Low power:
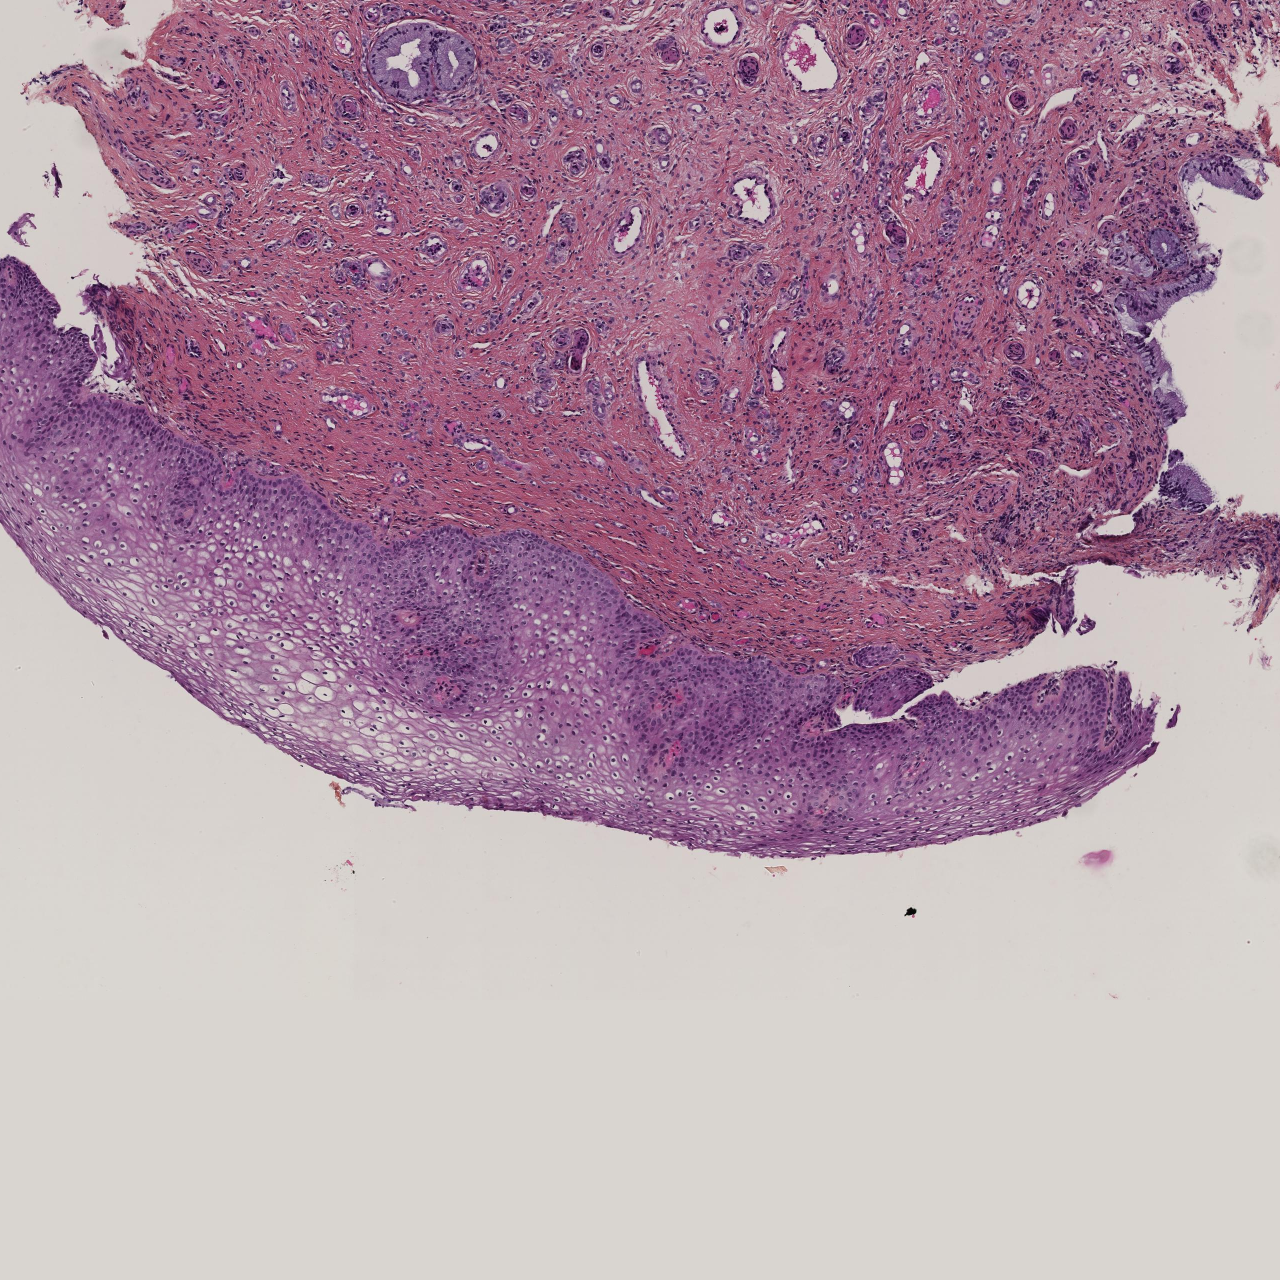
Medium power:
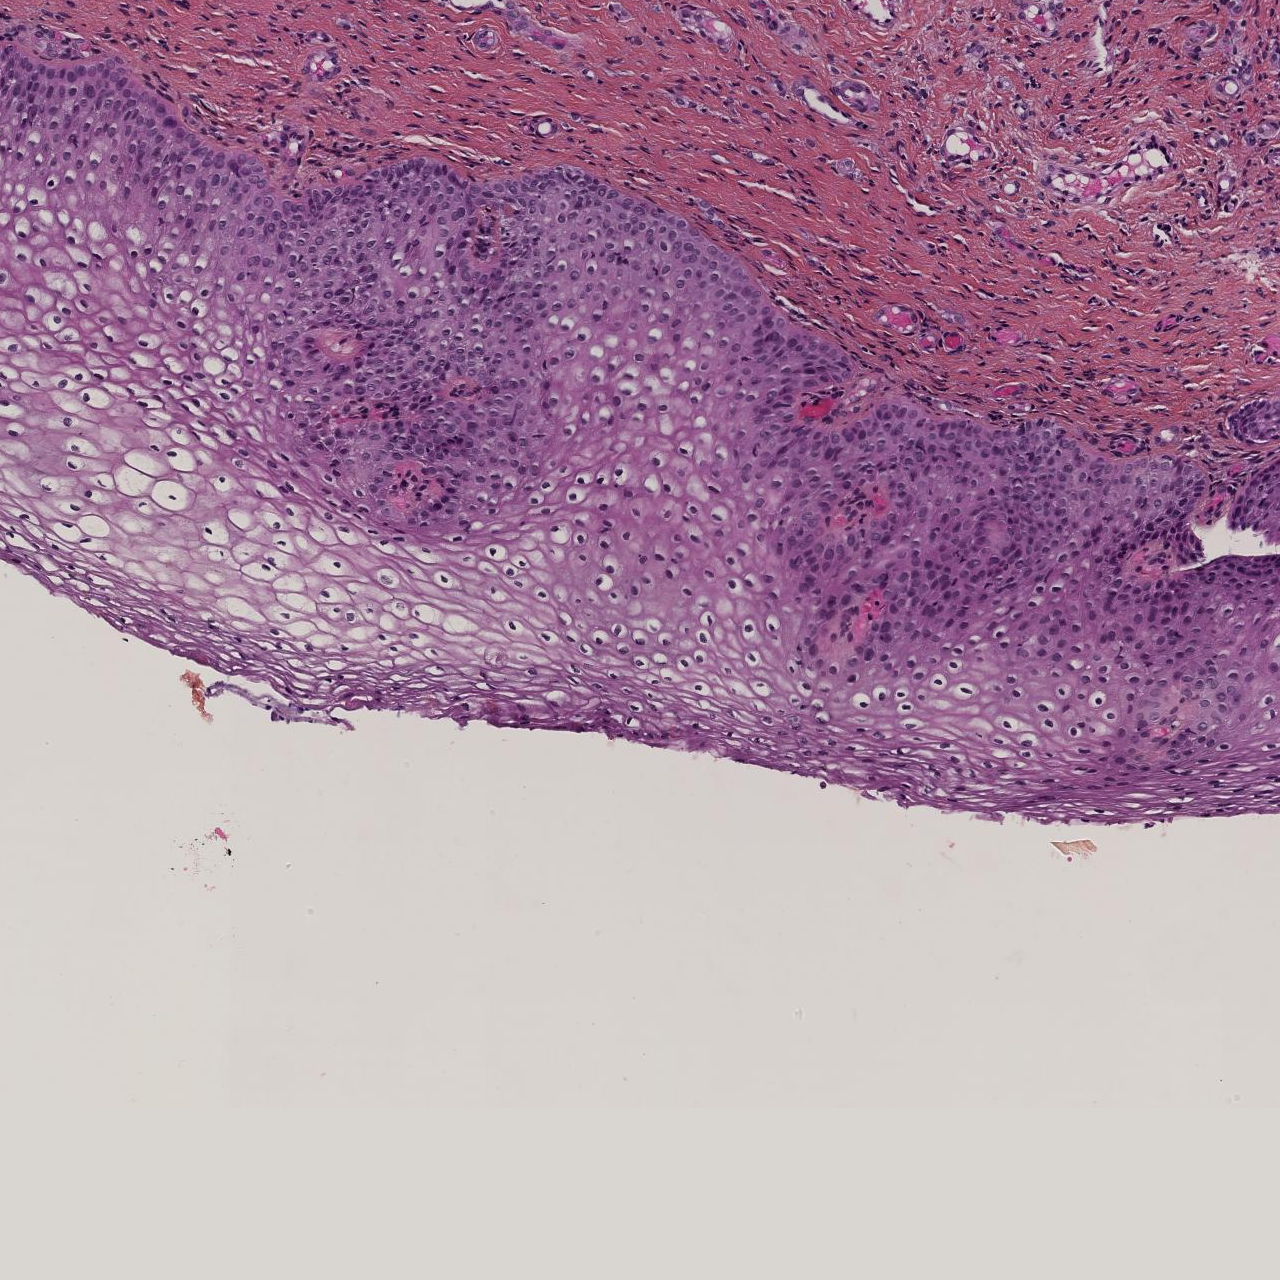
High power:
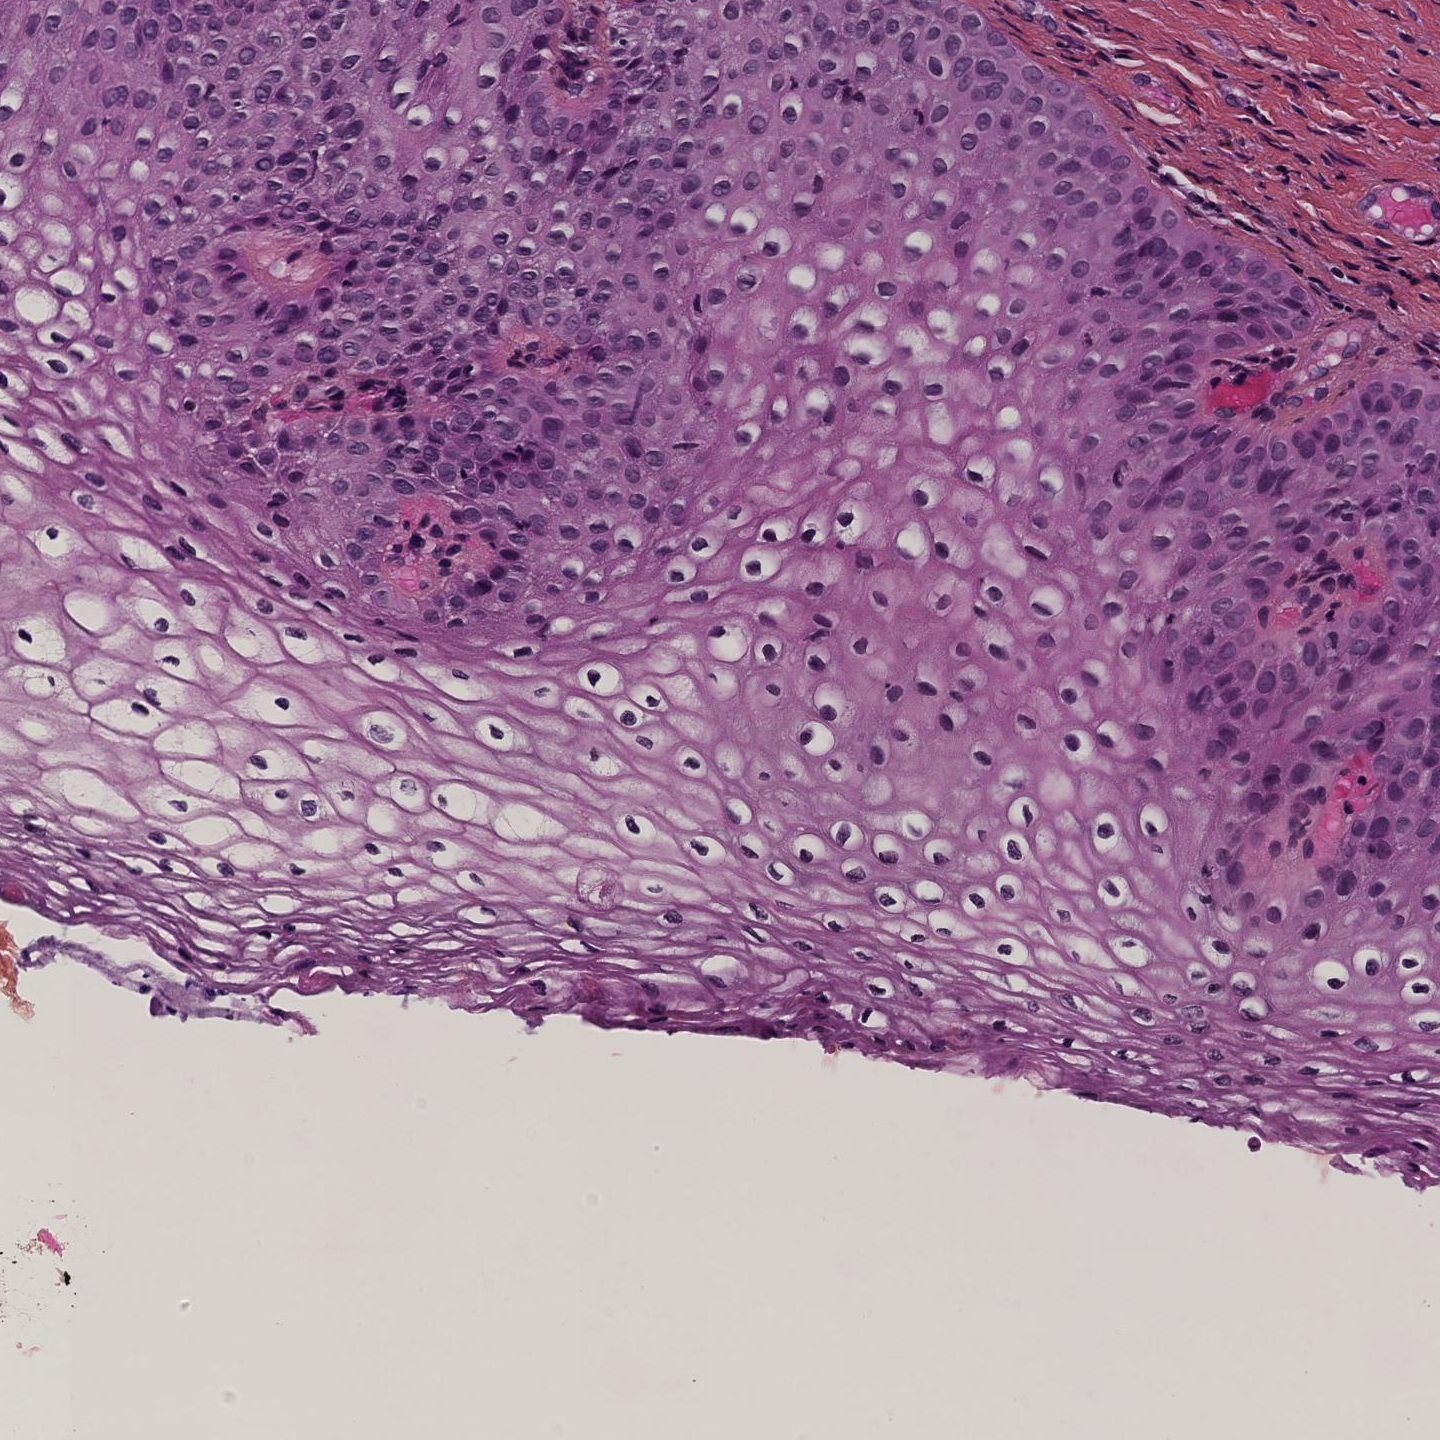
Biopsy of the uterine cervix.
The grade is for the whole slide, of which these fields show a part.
LSIL (low-grade squamous intraepithelial lesion).